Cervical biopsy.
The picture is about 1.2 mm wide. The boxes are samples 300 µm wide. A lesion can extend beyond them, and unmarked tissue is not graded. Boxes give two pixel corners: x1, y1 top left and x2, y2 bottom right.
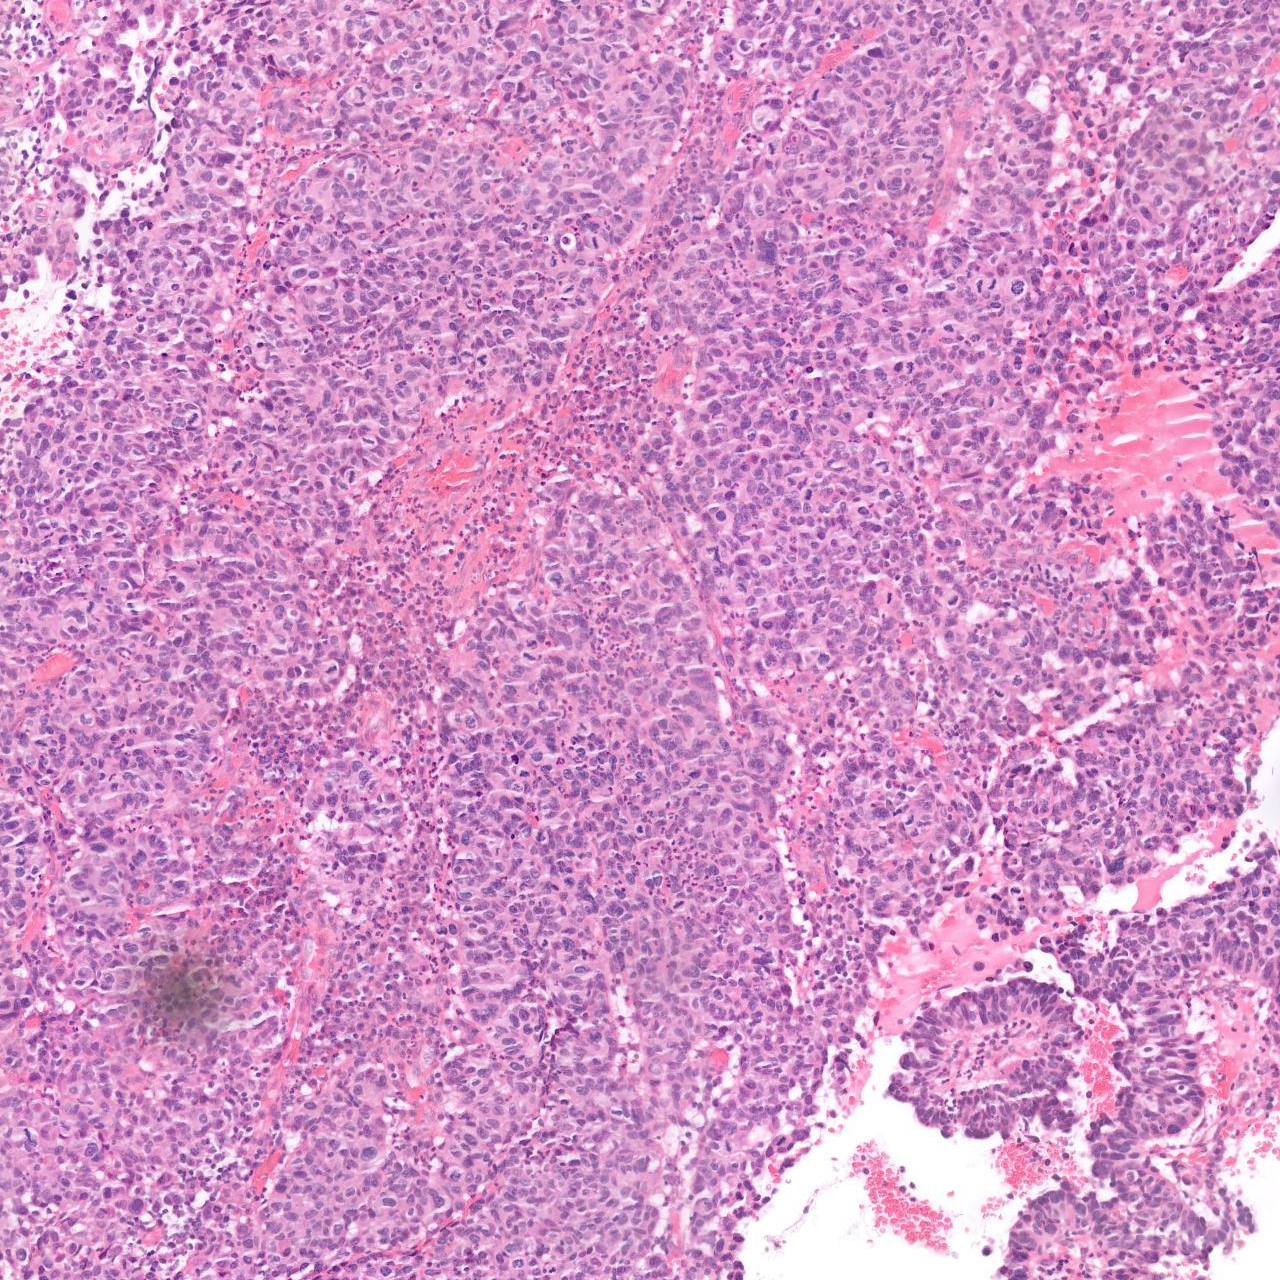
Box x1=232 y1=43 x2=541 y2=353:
Invasive cancer (squamous carcinoma).
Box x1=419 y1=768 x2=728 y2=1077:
Invasive cancer (squamous carcinoma).